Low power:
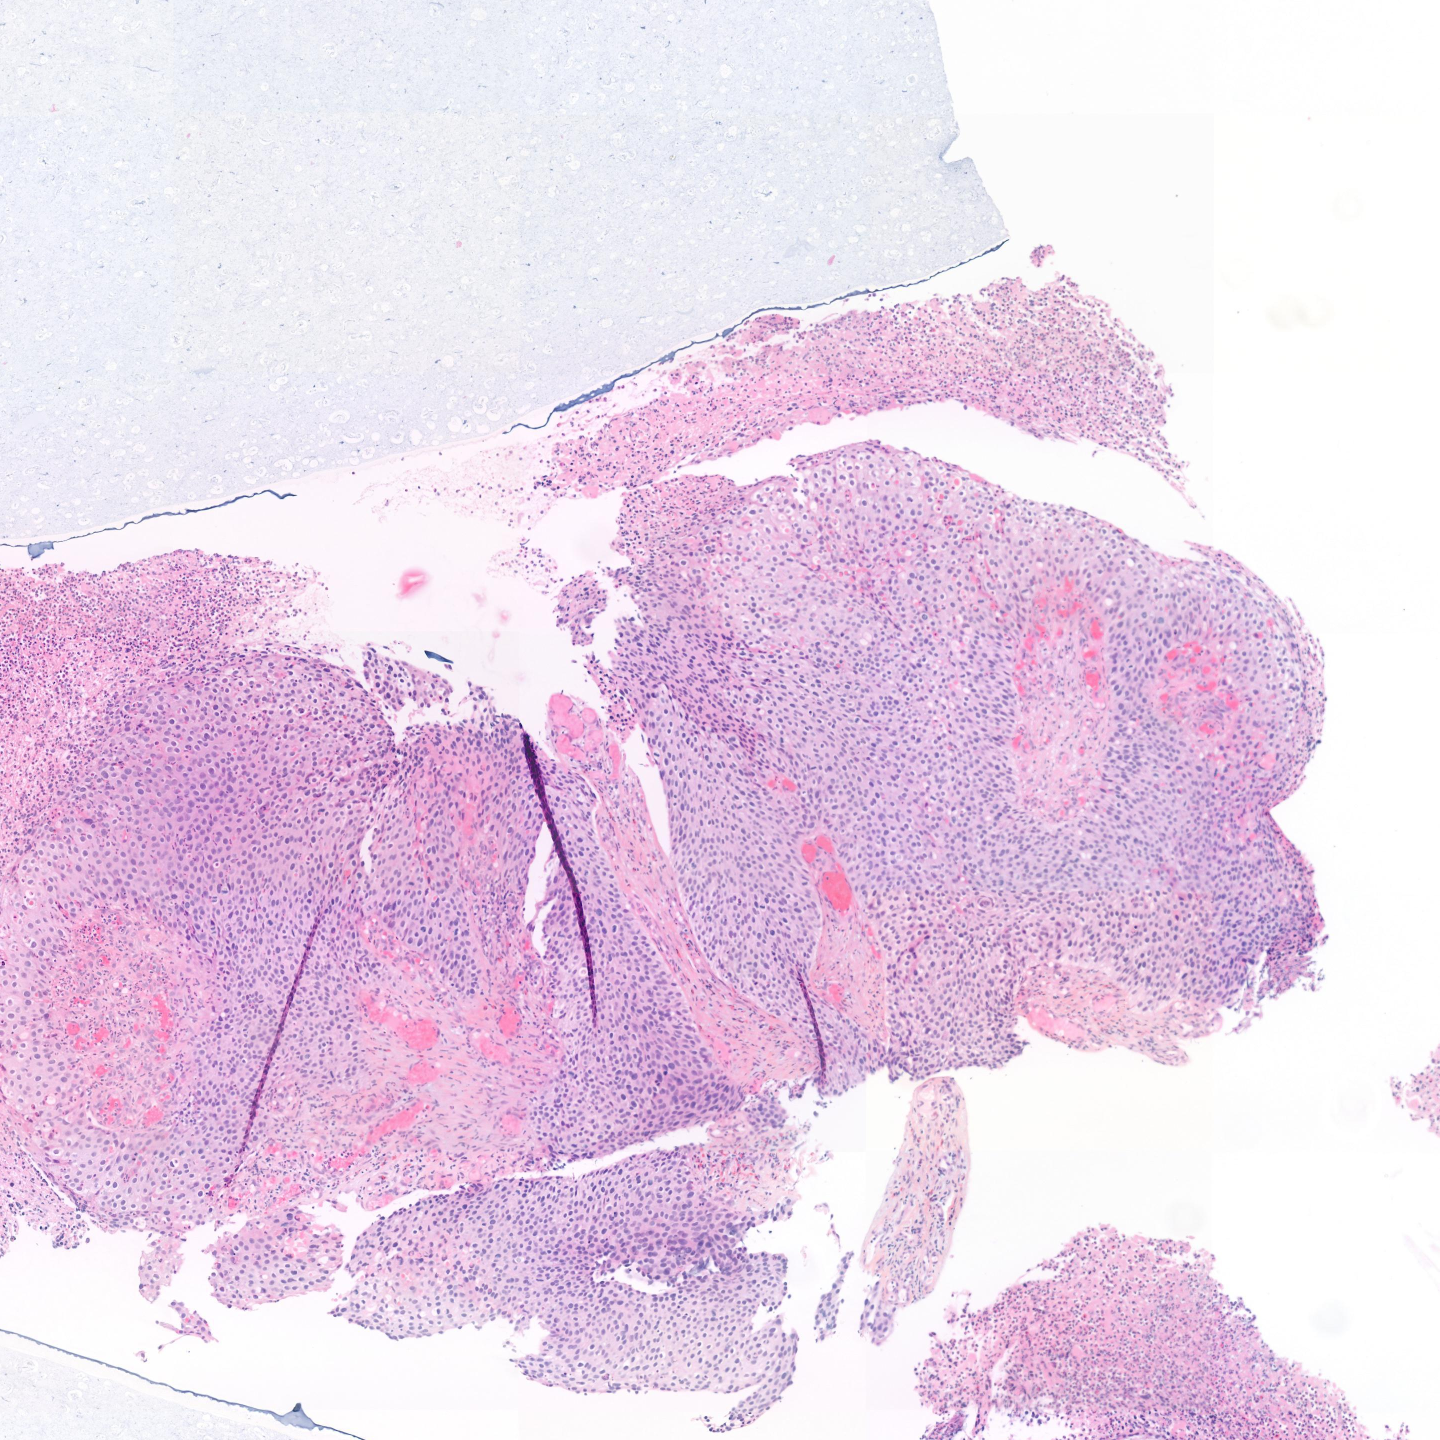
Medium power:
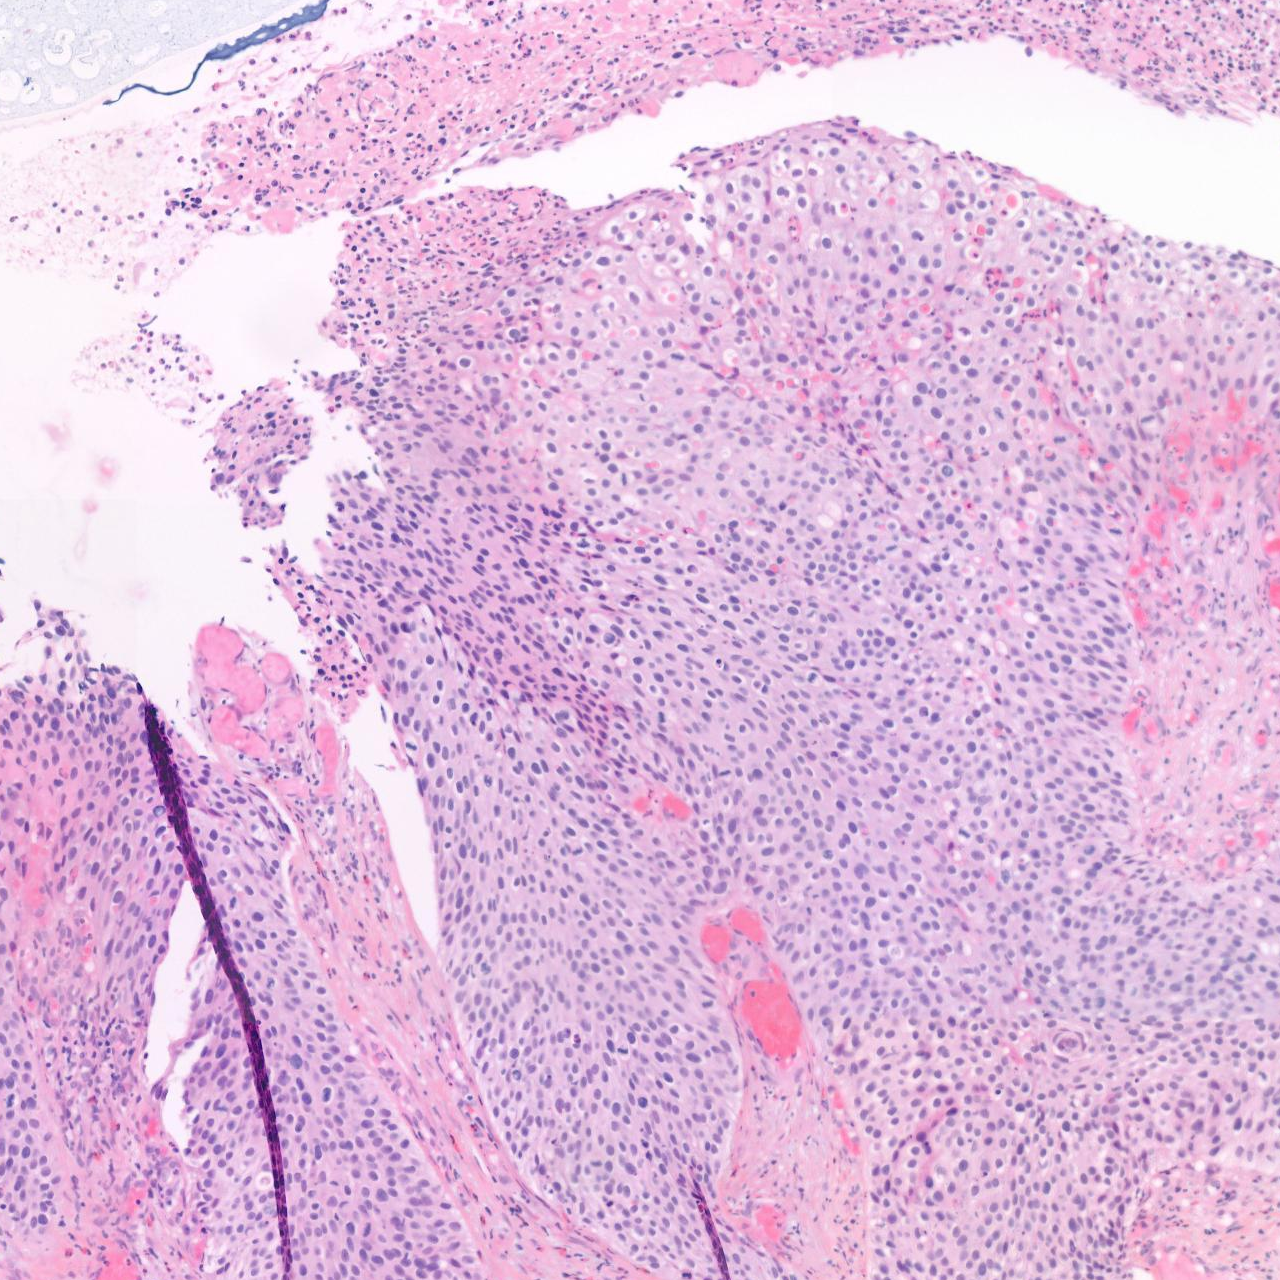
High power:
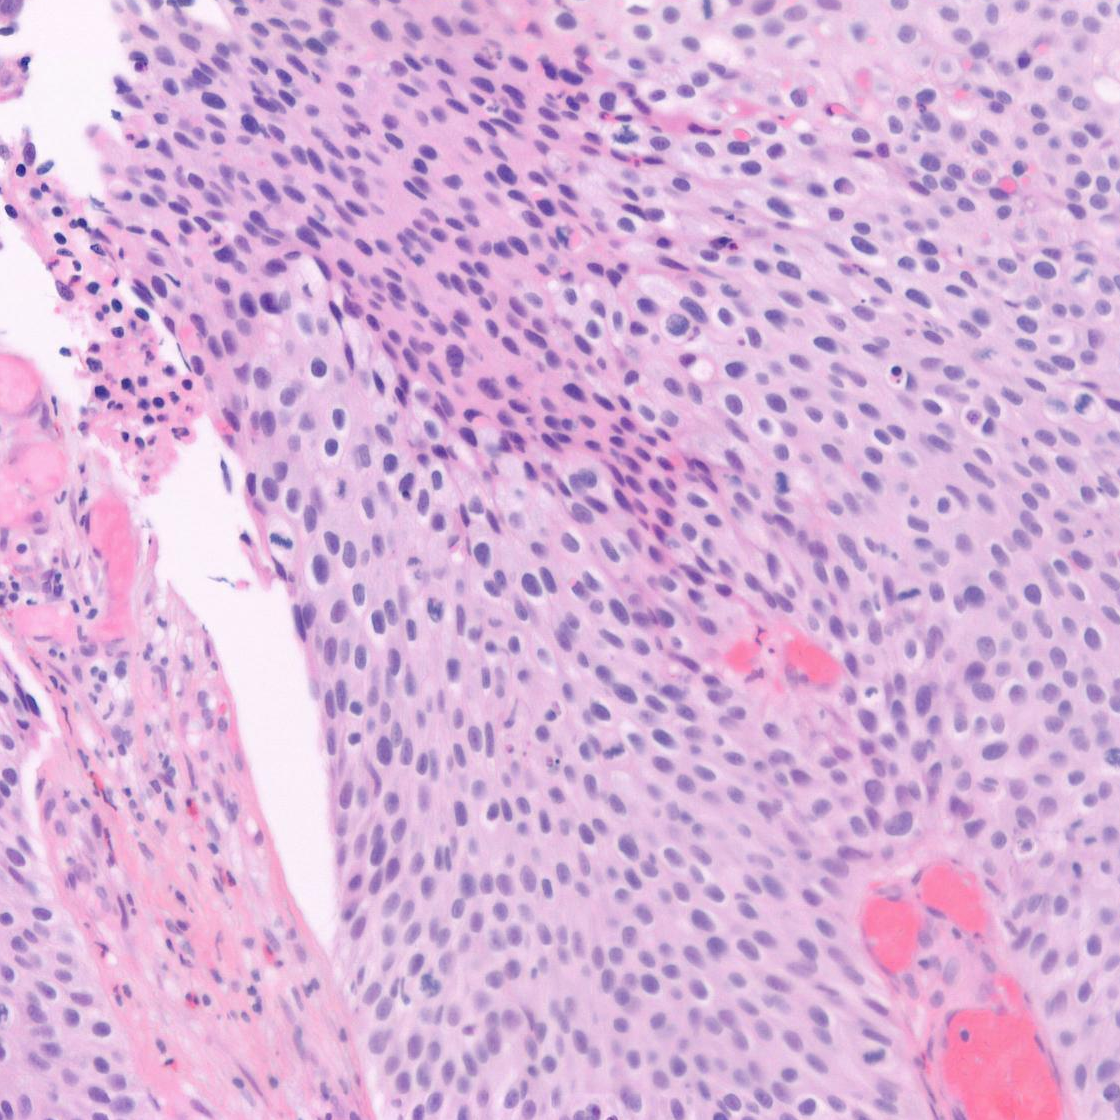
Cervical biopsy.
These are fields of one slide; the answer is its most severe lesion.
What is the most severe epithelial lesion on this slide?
High-grade squamous intraepithelial lesion.